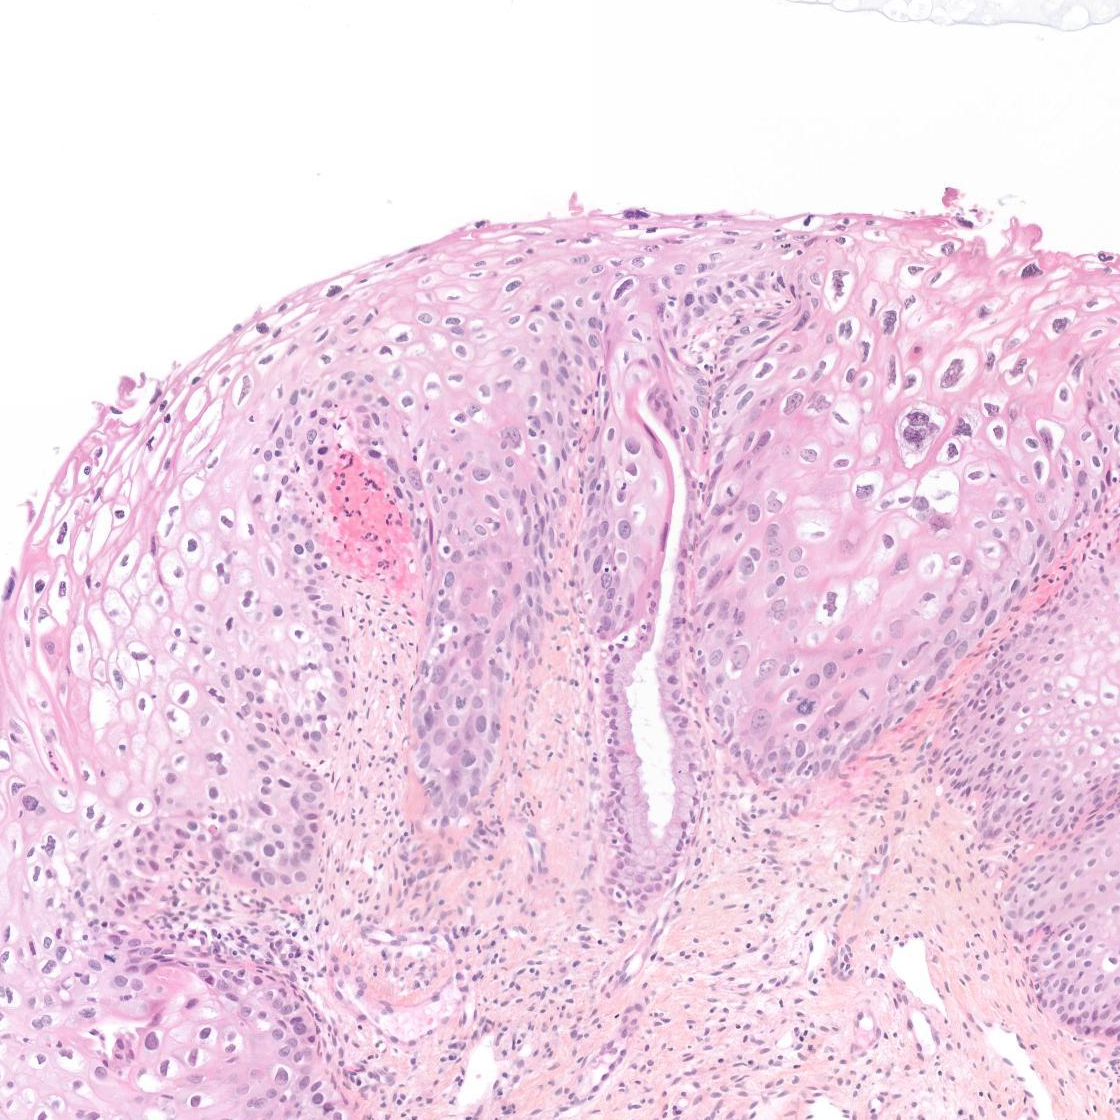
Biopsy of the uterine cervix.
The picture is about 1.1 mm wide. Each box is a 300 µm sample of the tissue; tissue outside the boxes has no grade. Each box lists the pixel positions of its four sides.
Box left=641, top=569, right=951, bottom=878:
Low-grade squamous intraepithelial lesion.
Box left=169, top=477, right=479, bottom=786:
Low-grade squamous intraepithelial lesion.
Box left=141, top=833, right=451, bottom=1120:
Low-grade squamous intraepithelial lesion.